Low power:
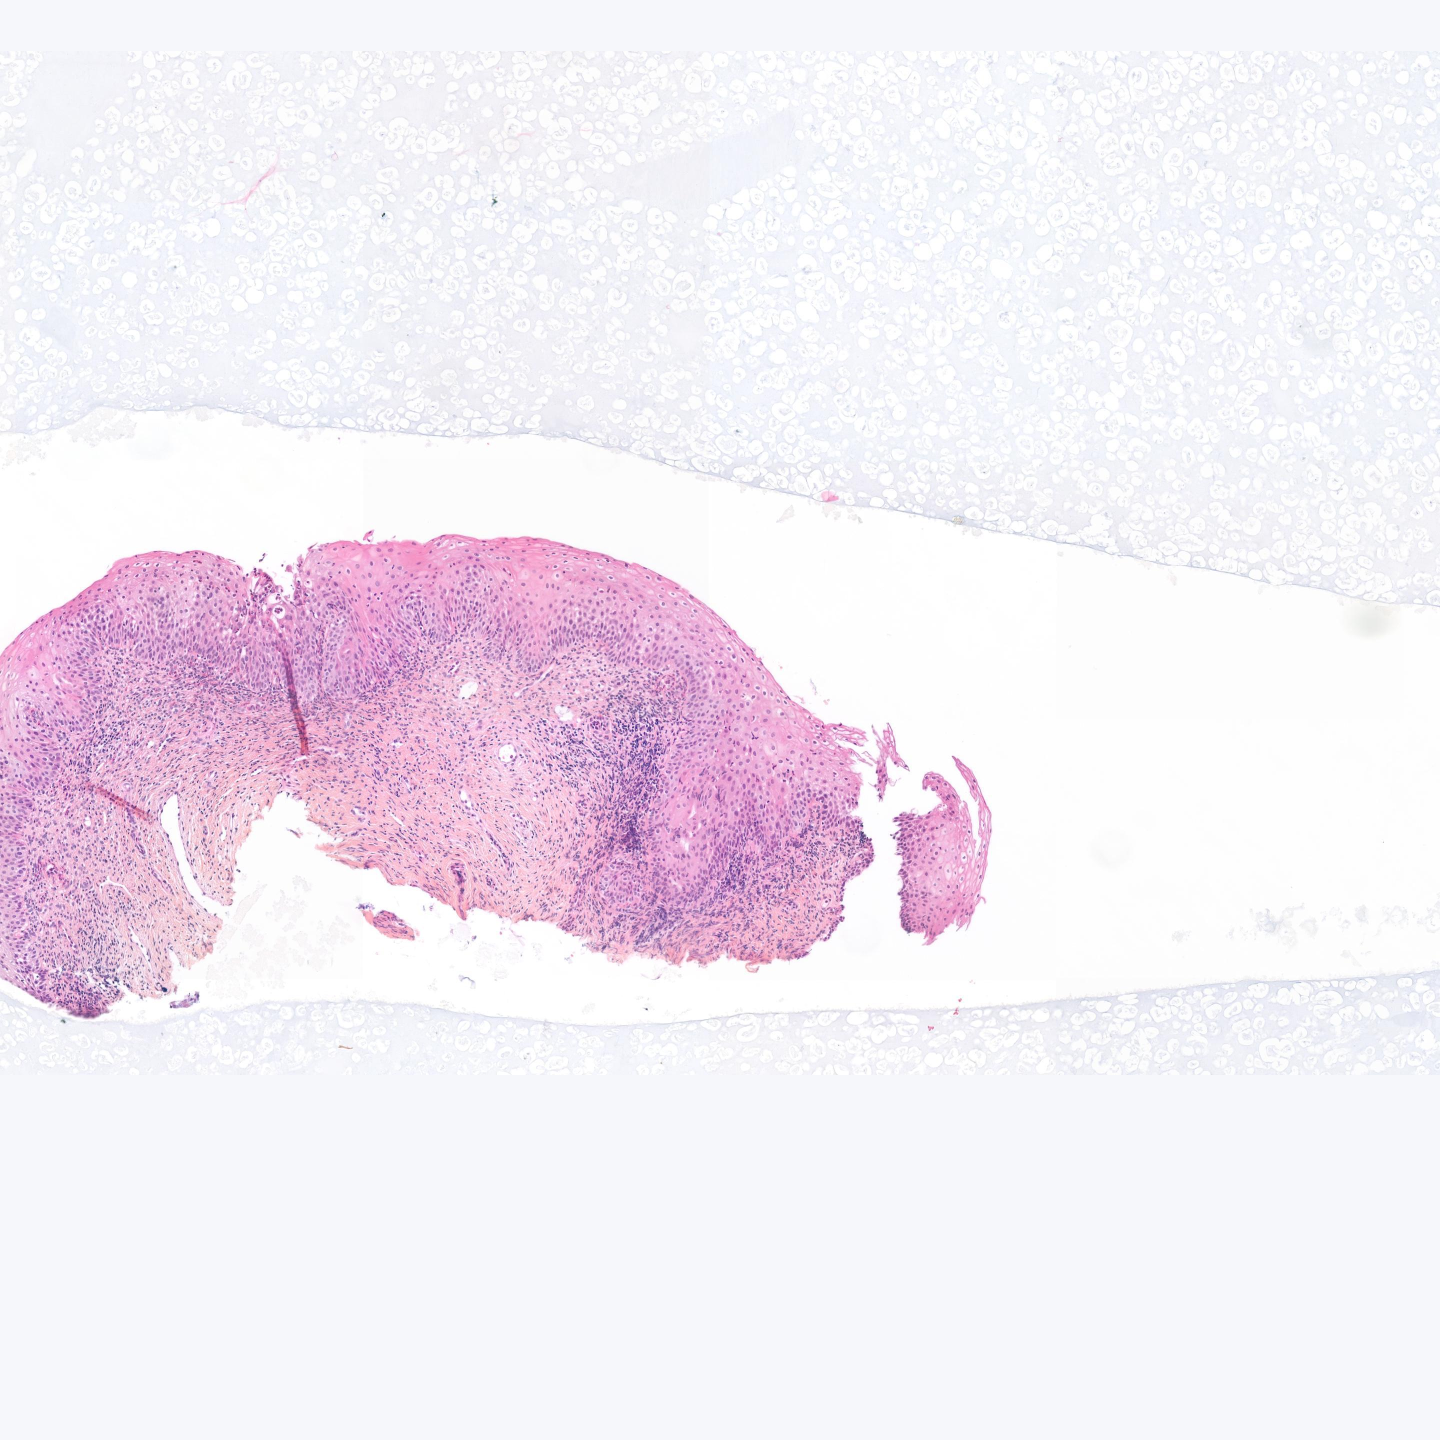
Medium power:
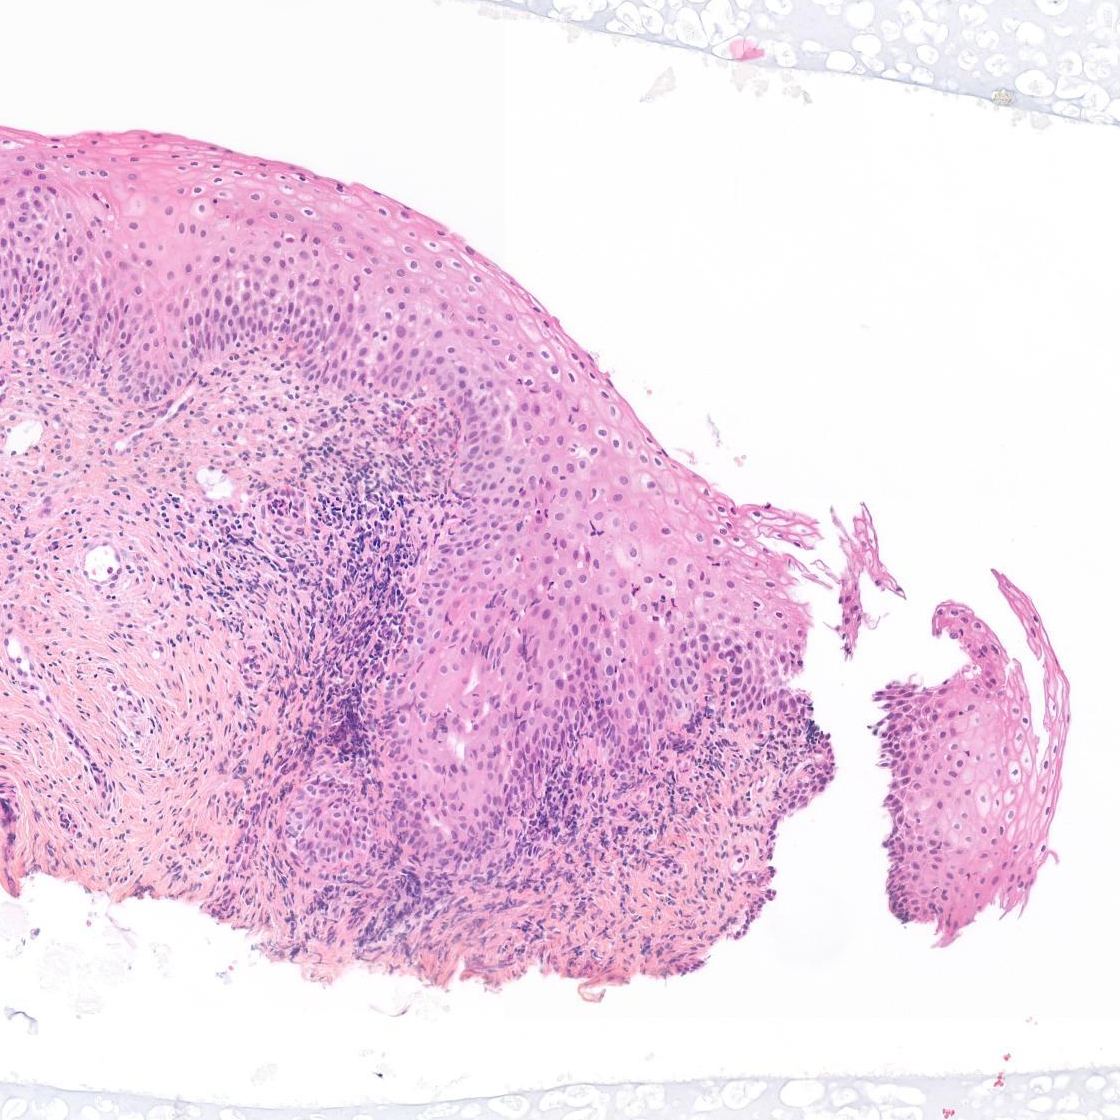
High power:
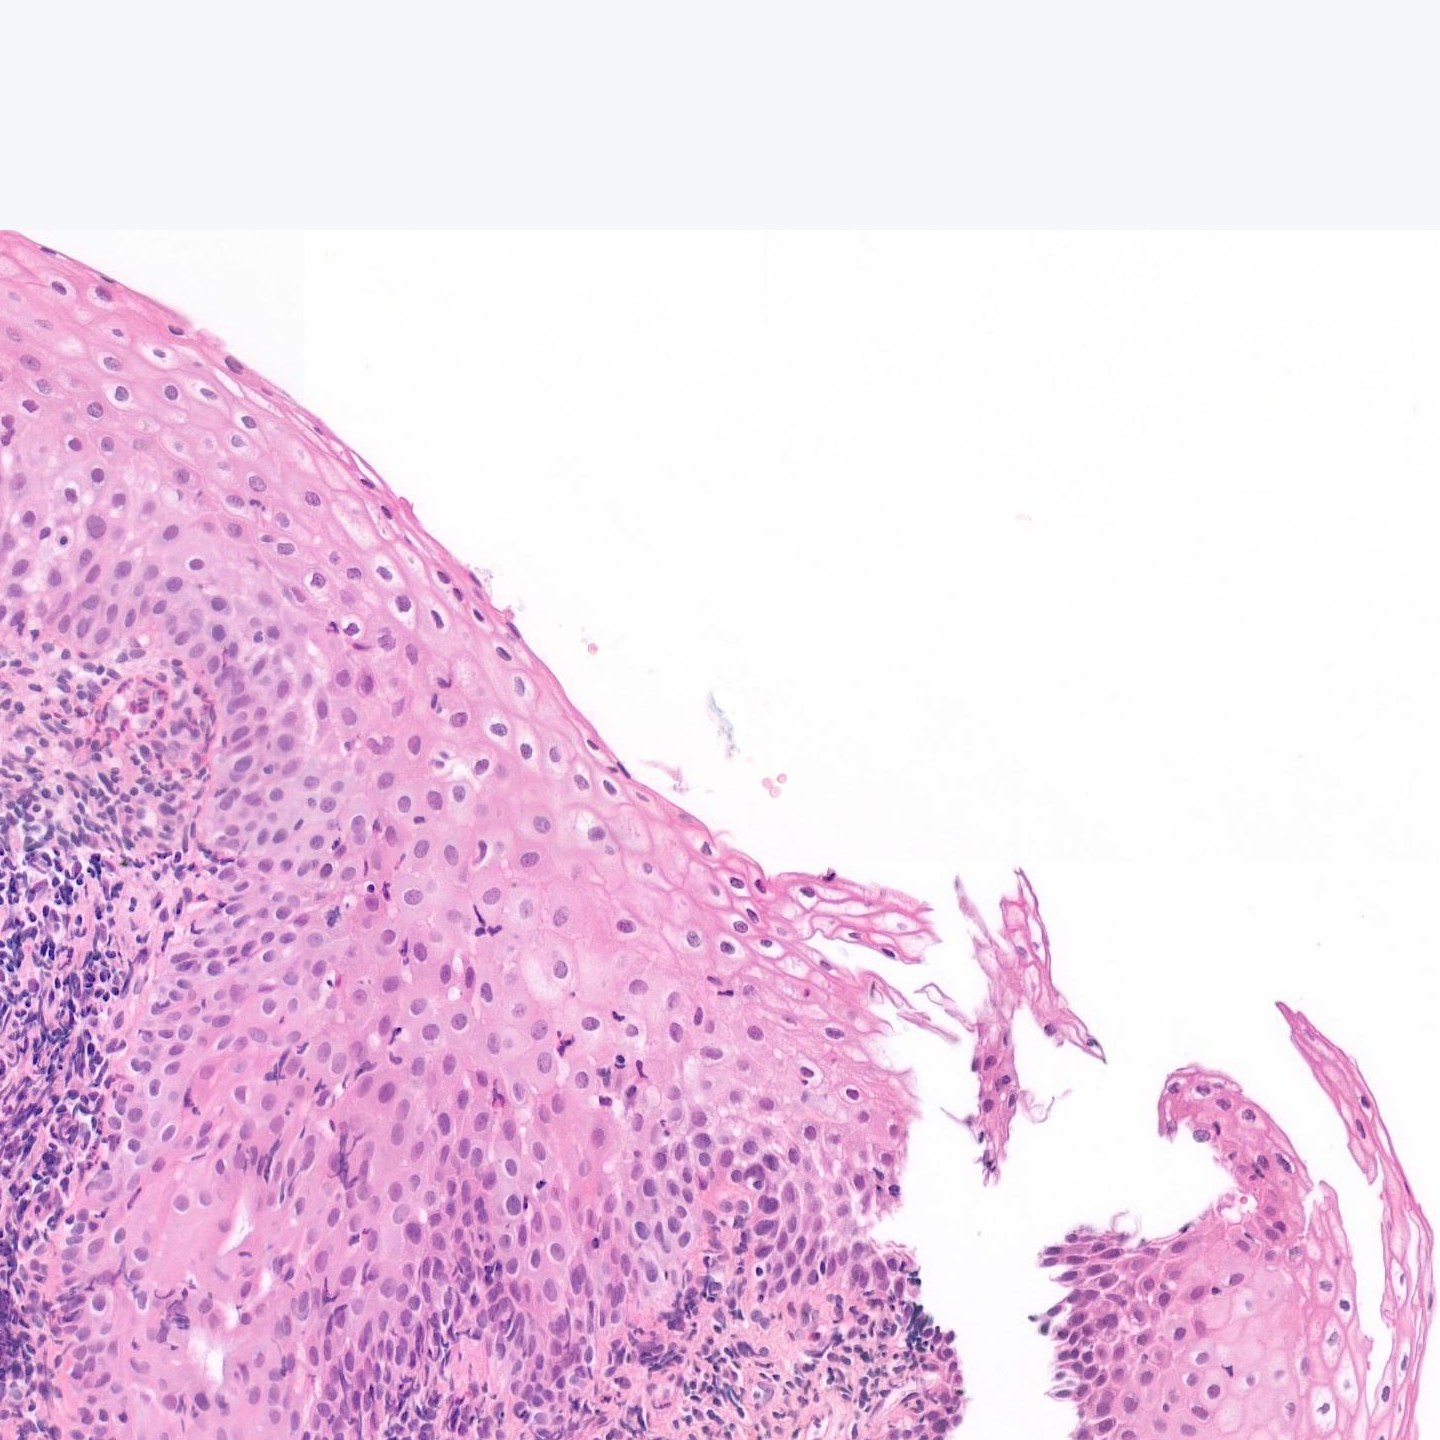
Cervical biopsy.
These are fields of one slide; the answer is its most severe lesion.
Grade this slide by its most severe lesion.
Most severe finding on the slide: LSIL (low-grade squamous intraepithelial lesion).